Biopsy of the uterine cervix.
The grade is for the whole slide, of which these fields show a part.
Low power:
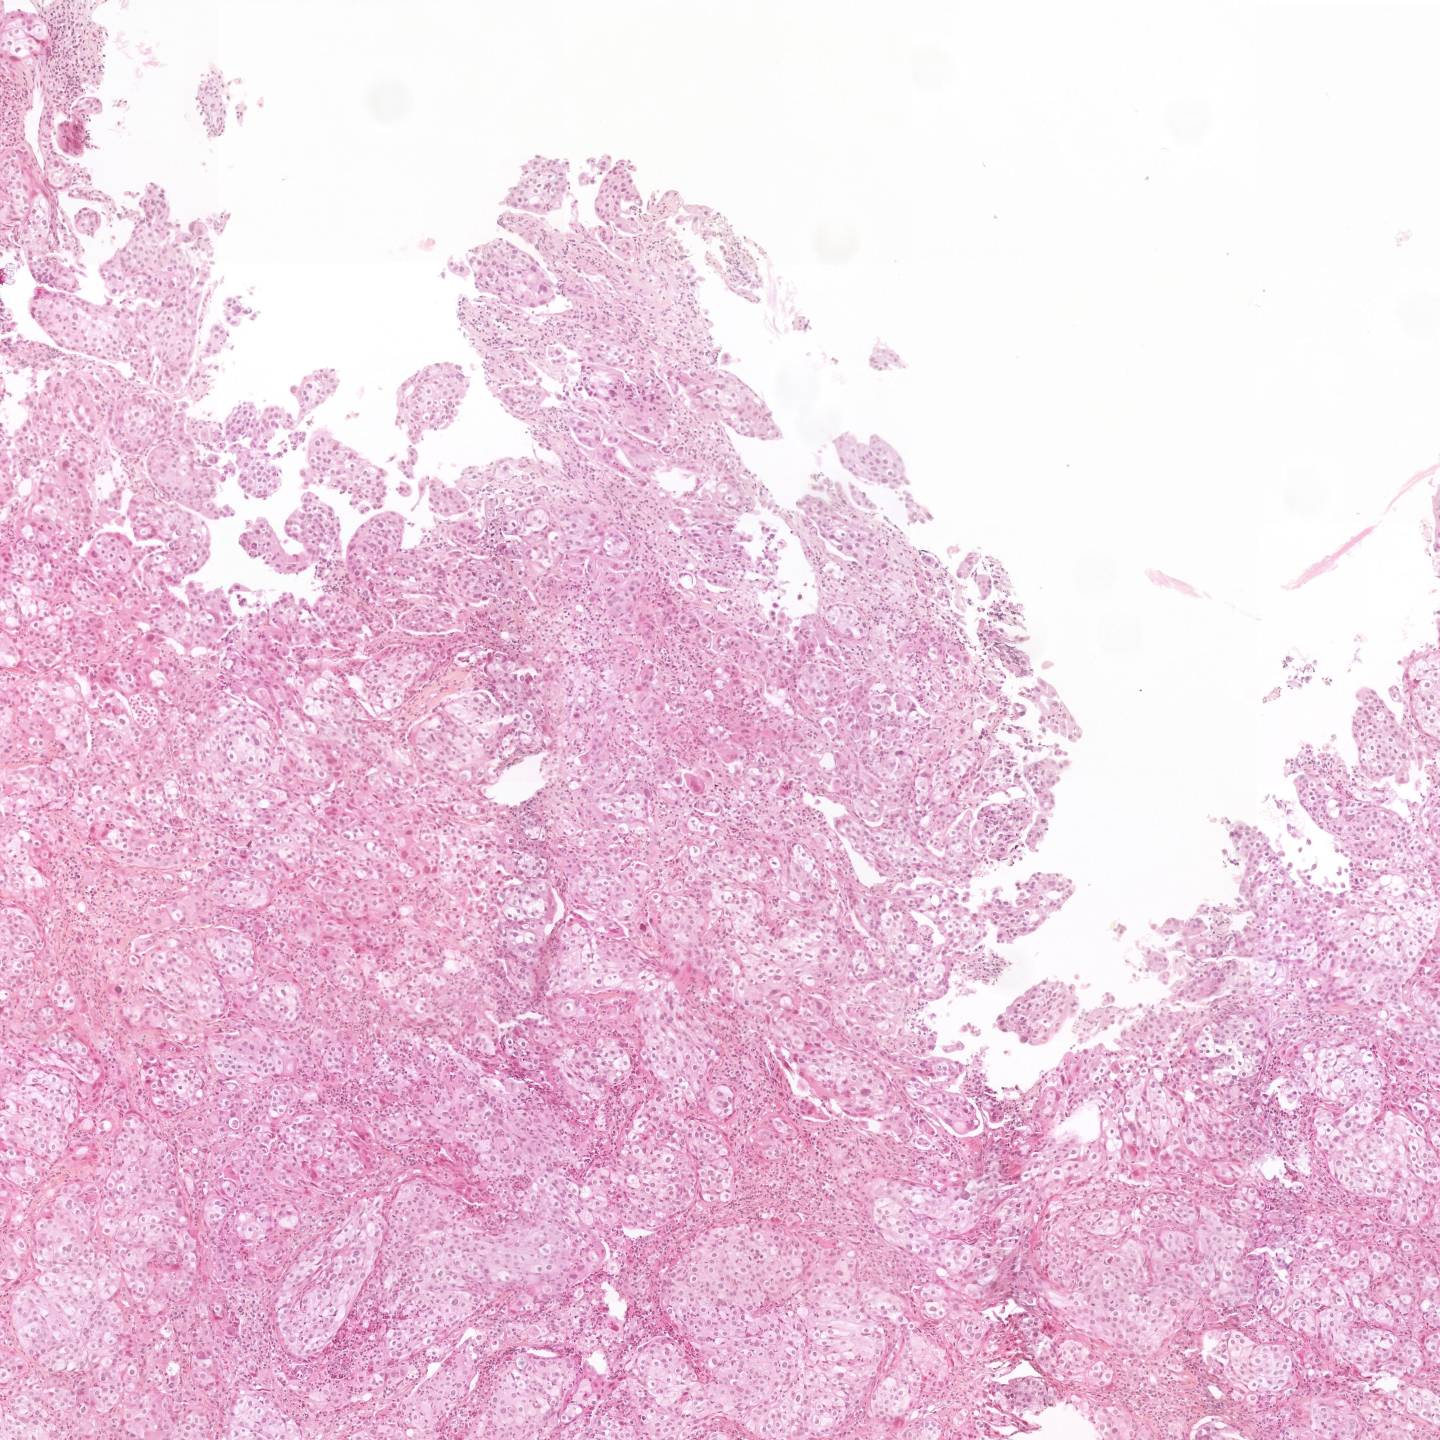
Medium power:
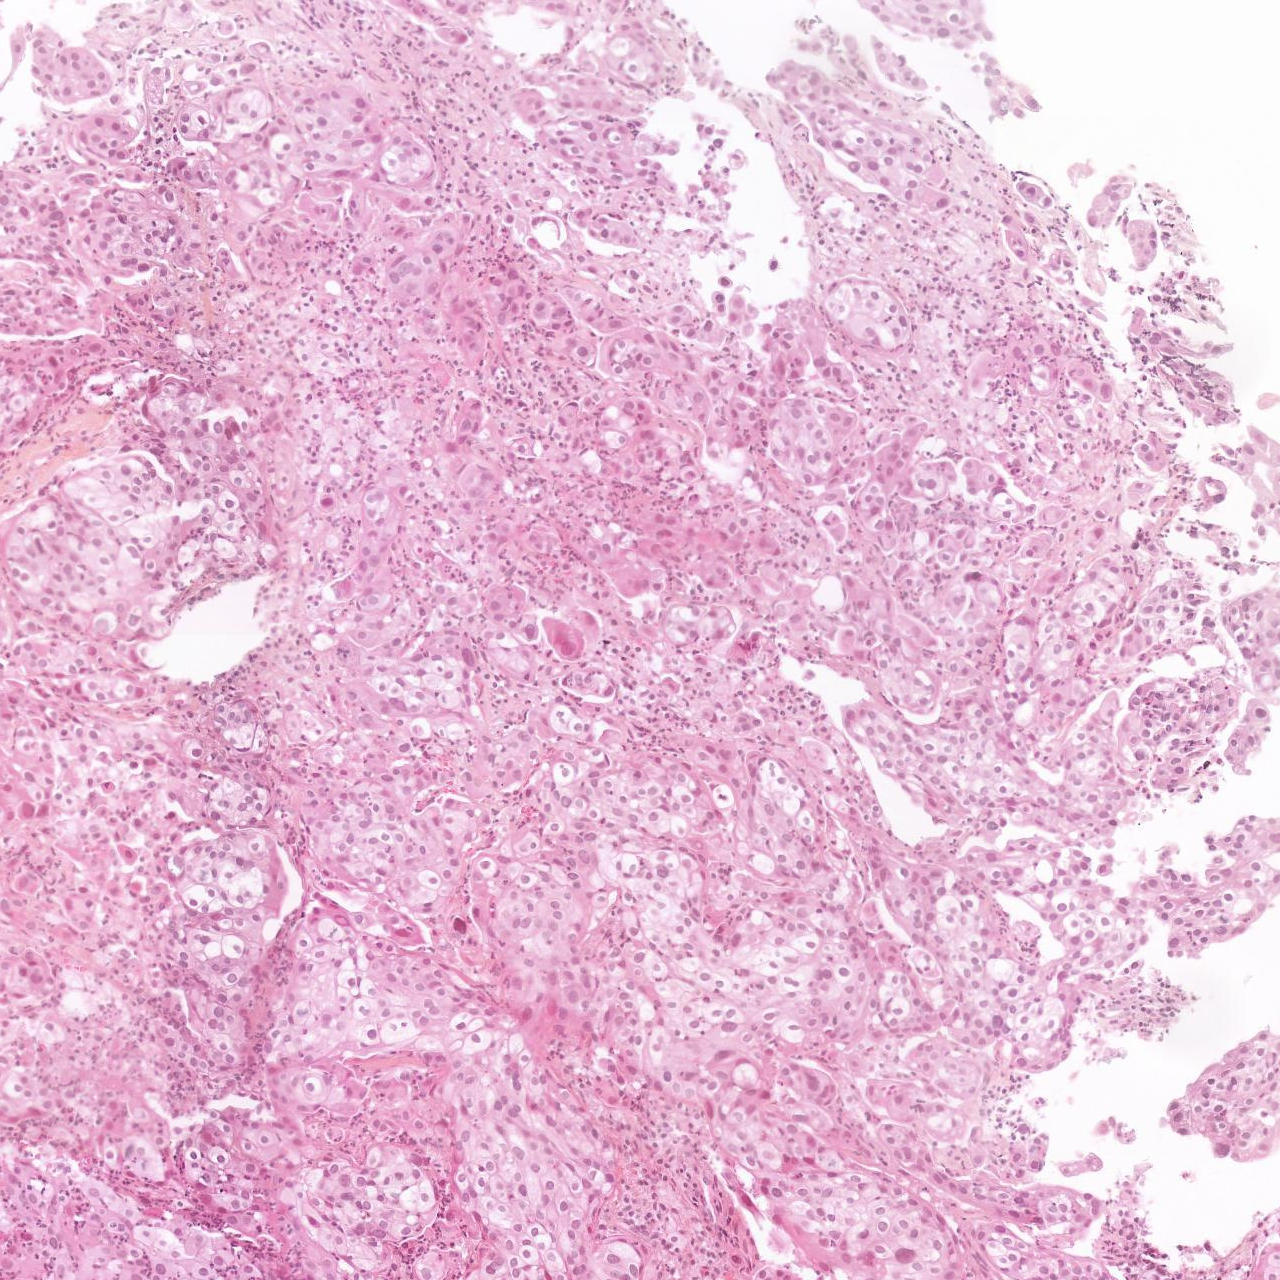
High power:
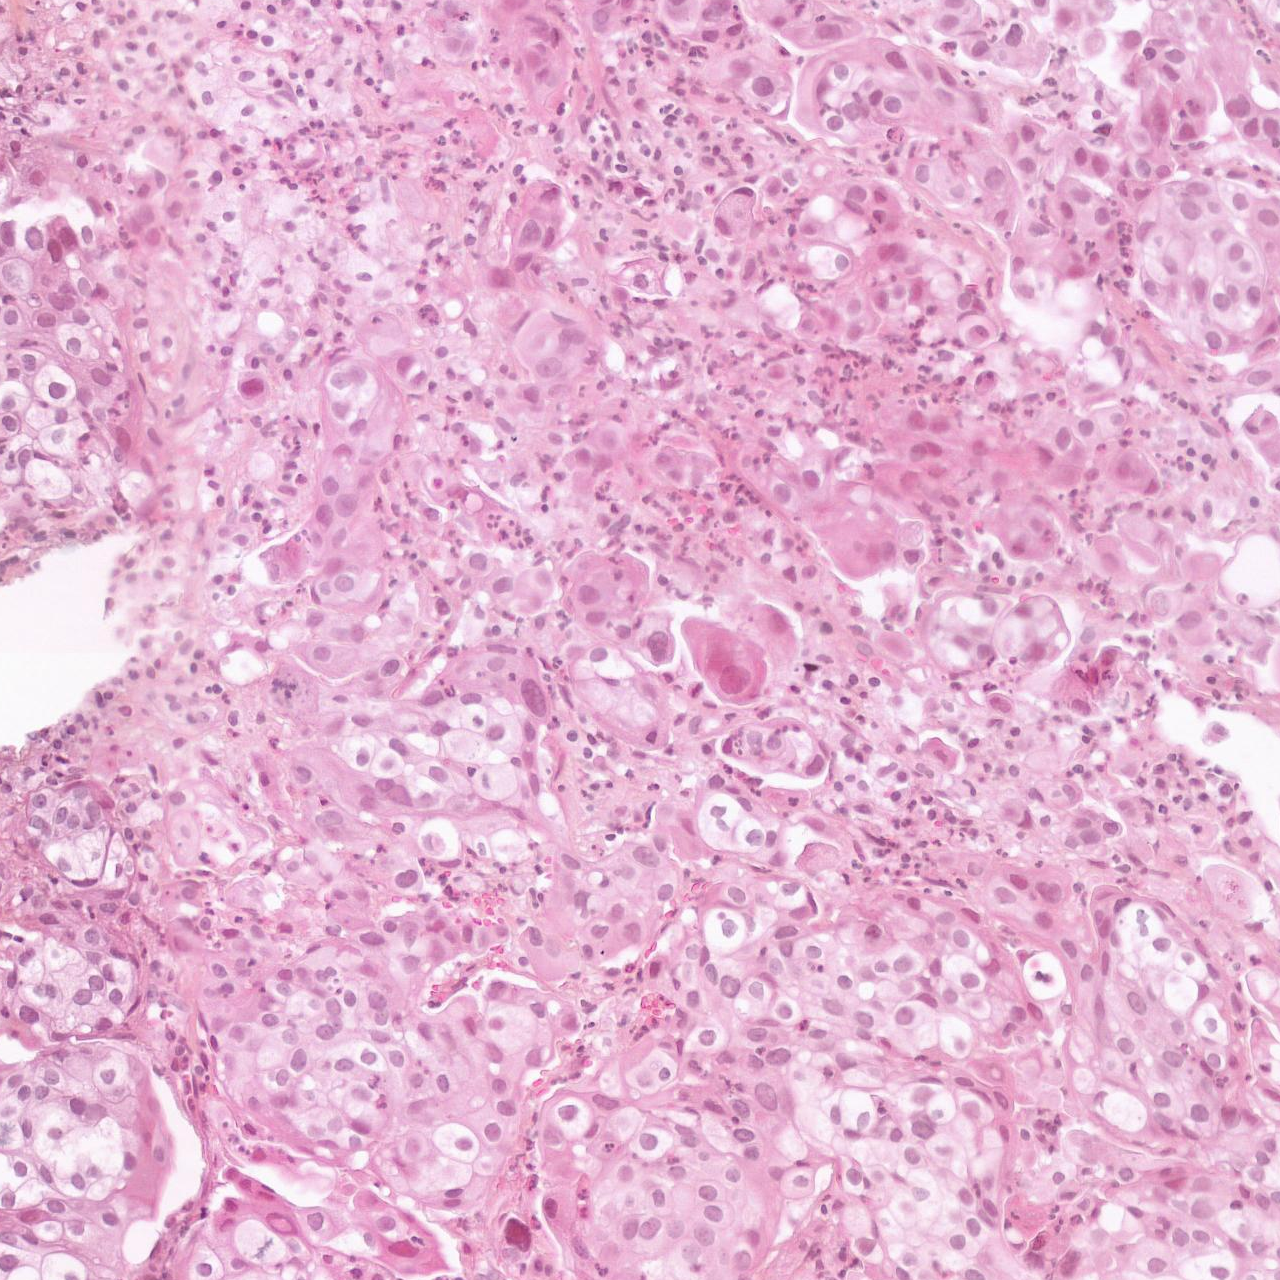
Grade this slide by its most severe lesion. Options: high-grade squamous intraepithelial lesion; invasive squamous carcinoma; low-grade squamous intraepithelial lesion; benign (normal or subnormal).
Invasive squamous carcinoma.